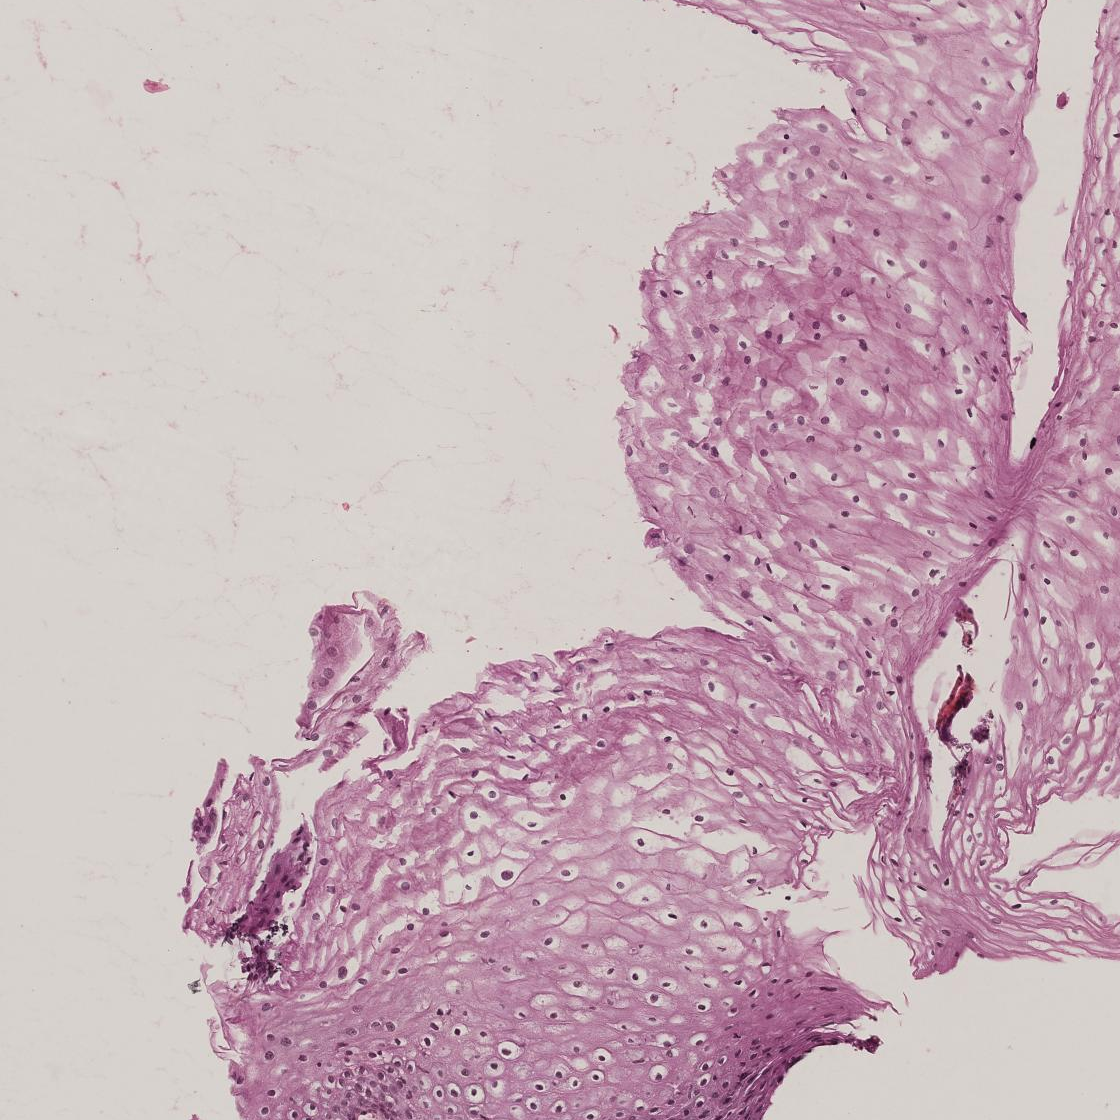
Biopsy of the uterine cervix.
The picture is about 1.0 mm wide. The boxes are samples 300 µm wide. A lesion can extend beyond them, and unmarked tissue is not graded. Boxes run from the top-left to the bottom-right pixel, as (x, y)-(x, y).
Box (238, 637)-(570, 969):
Benign.
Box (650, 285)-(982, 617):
Benign.